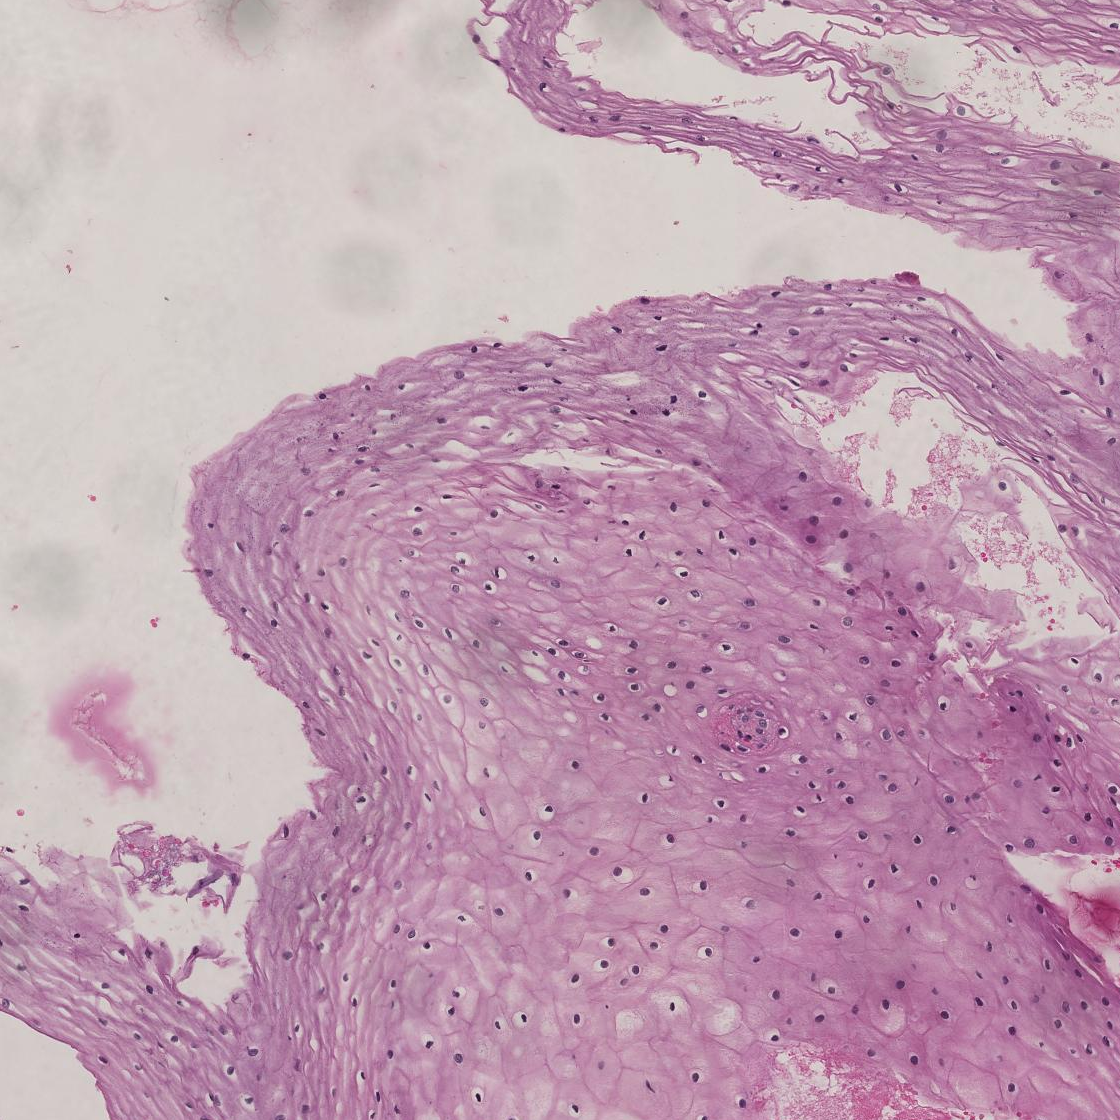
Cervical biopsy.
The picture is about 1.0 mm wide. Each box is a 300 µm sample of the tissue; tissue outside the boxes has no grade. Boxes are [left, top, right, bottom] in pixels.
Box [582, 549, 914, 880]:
Benign.